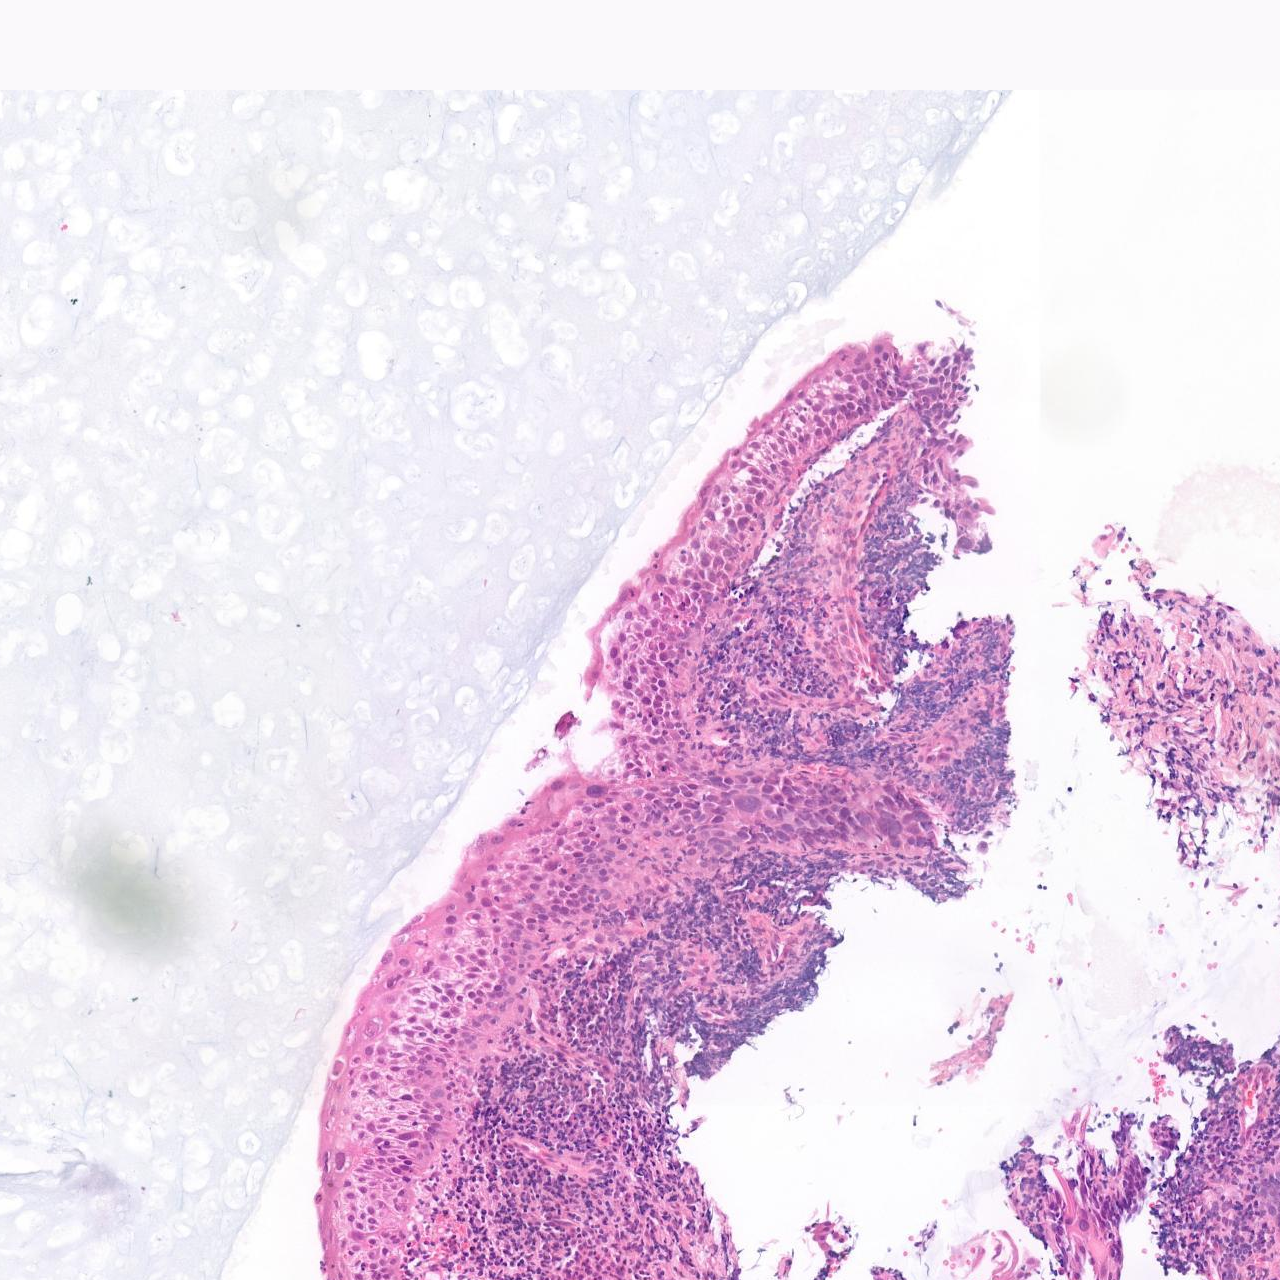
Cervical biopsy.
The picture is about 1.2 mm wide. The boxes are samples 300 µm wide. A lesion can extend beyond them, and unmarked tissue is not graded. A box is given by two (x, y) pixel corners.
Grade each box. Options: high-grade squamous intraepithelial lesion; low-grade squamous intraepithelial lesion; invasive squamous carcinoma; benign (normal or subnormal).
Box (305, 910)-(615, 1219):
Low-grade squamous intraepithelial lesion.
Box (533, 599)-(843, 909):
Low-grade squamous intraepithelial lesion.